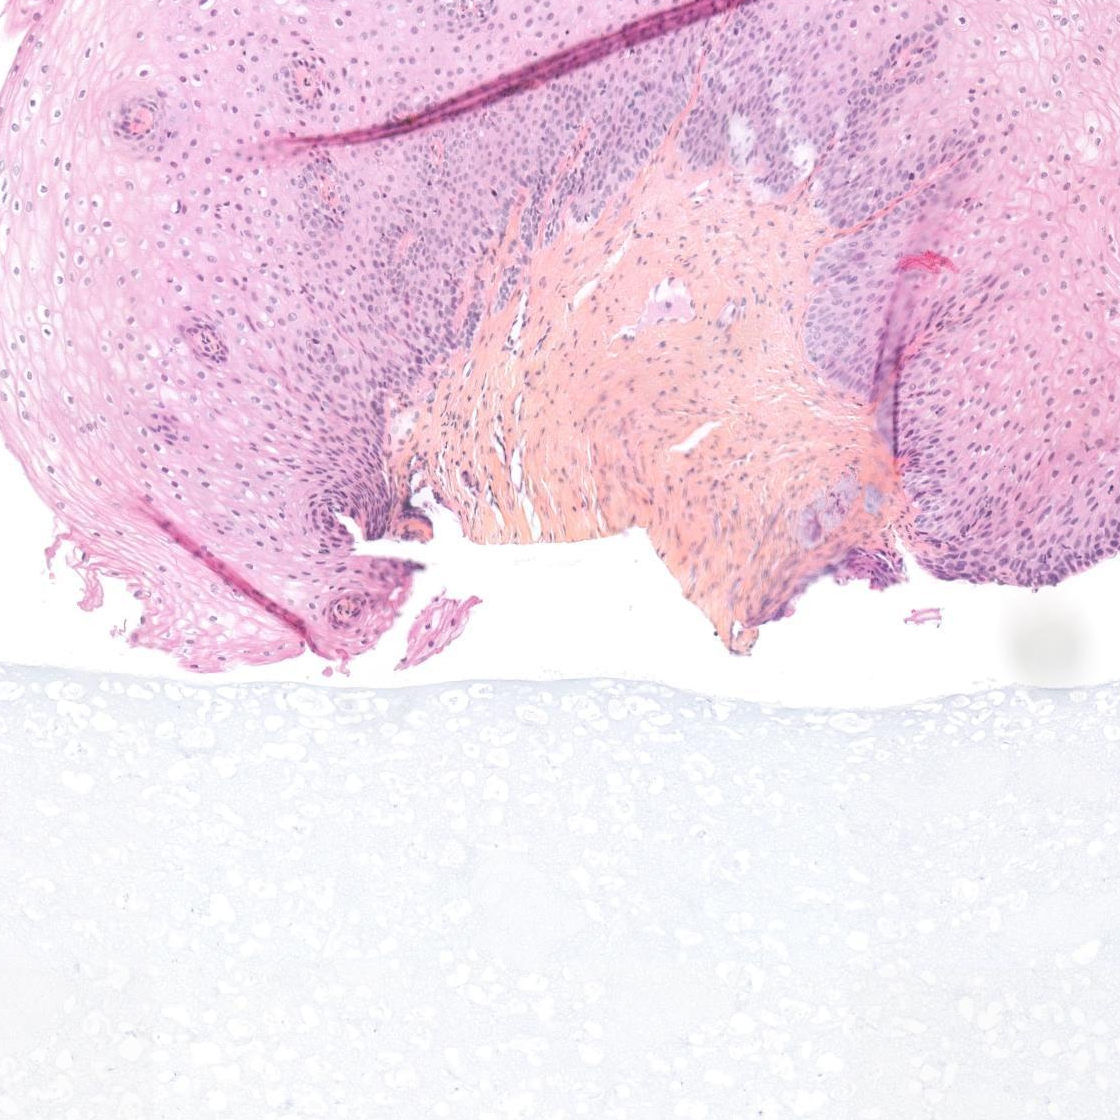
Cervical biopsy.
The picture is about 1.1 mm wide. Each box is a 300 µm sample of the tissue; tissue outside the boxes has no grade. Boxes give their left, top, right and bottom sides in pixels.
Benign: left=734, top=280, right=1044, bottom=589; left=210, top=302, right=520, bottom=611